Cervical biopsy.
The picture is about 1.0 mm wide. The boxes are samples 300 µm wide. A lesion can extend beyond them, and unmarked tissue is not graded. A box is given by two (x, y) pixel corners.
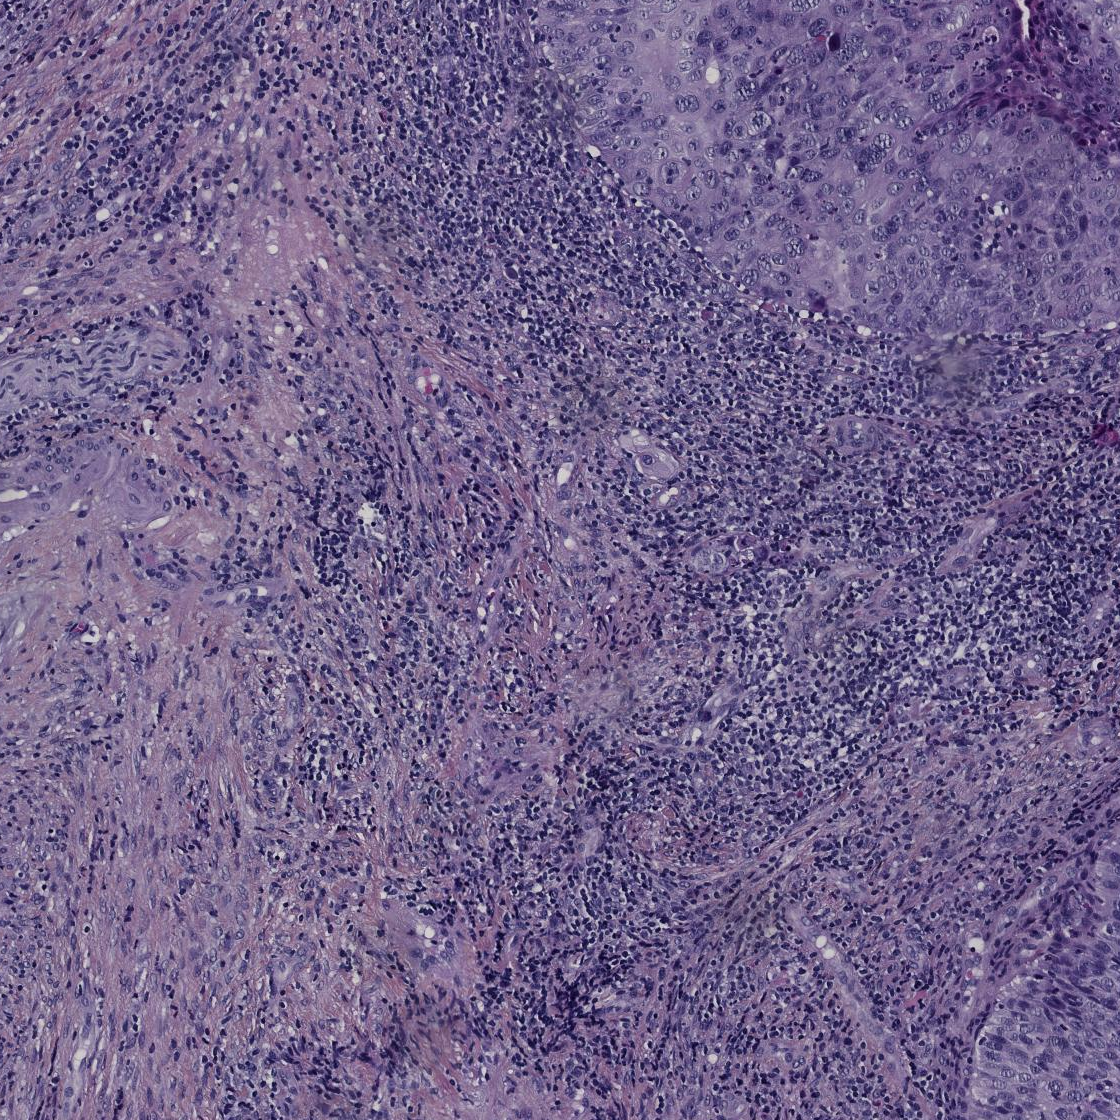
Invasive cancer (squamous carcinoma): (567, 412)-(898, 743)